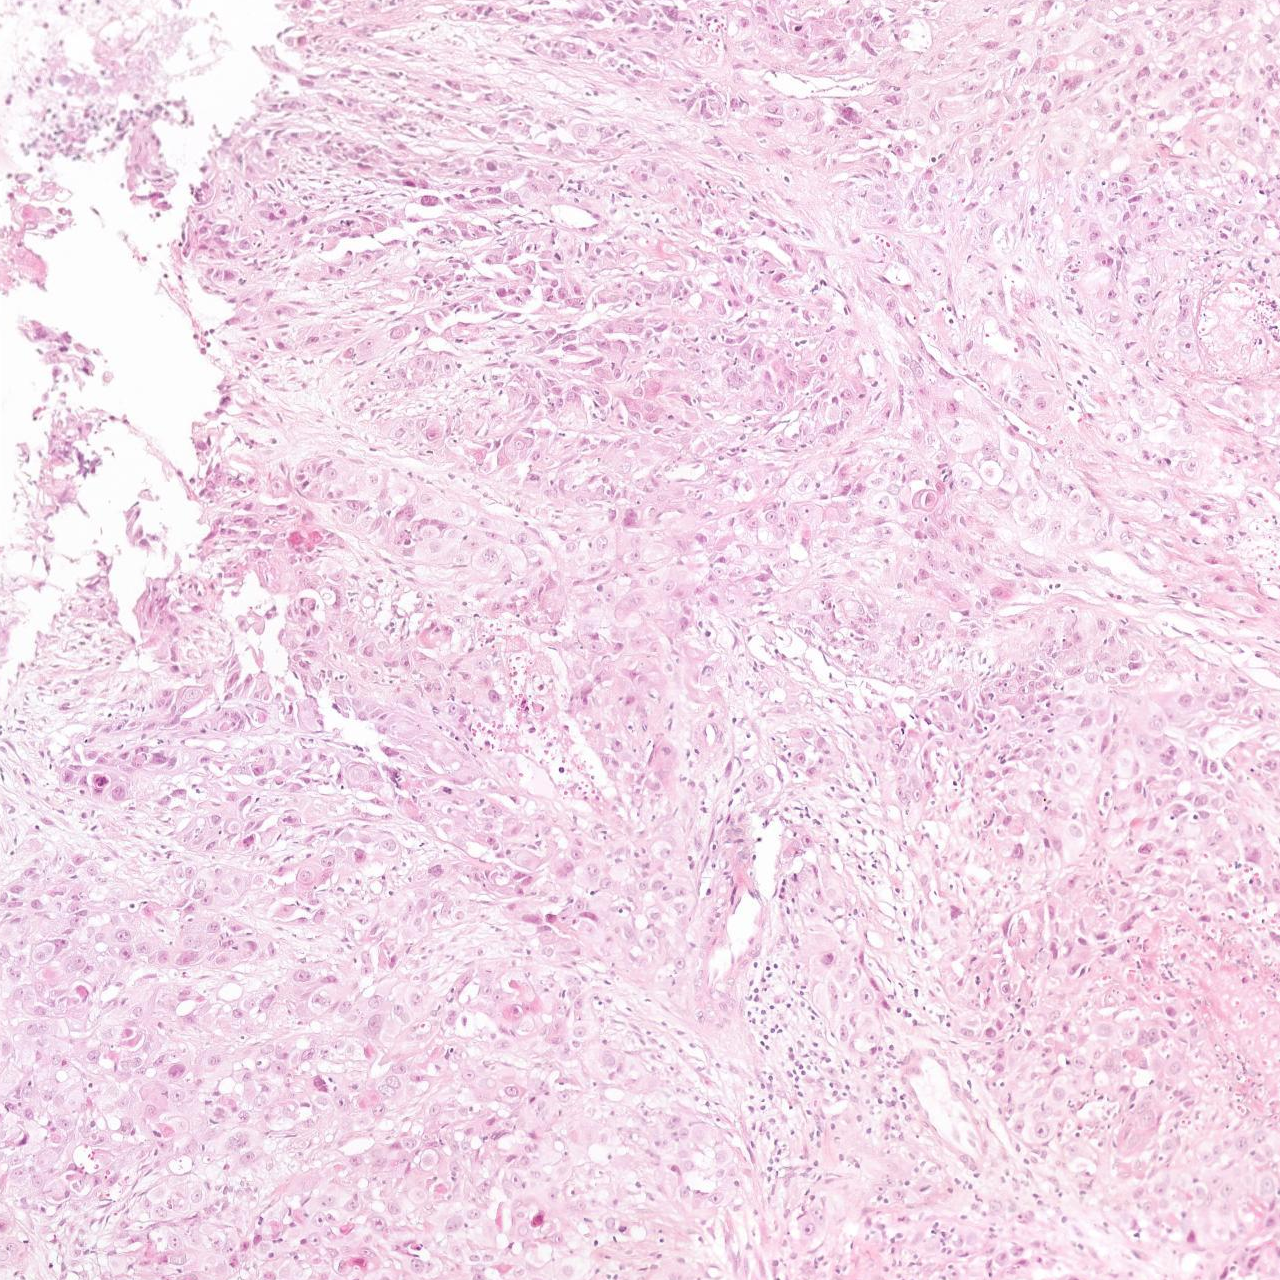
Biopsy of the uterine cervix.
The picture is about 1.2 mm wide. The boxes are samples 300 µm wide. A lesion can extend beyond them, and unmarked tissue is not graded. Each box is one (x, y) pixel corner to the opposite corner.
Invasive cancer (squamous carcinoma): (823, 321) to (1133, 631); (117, 743) to (427, 1053); (747, 862) to (1056, 1171)